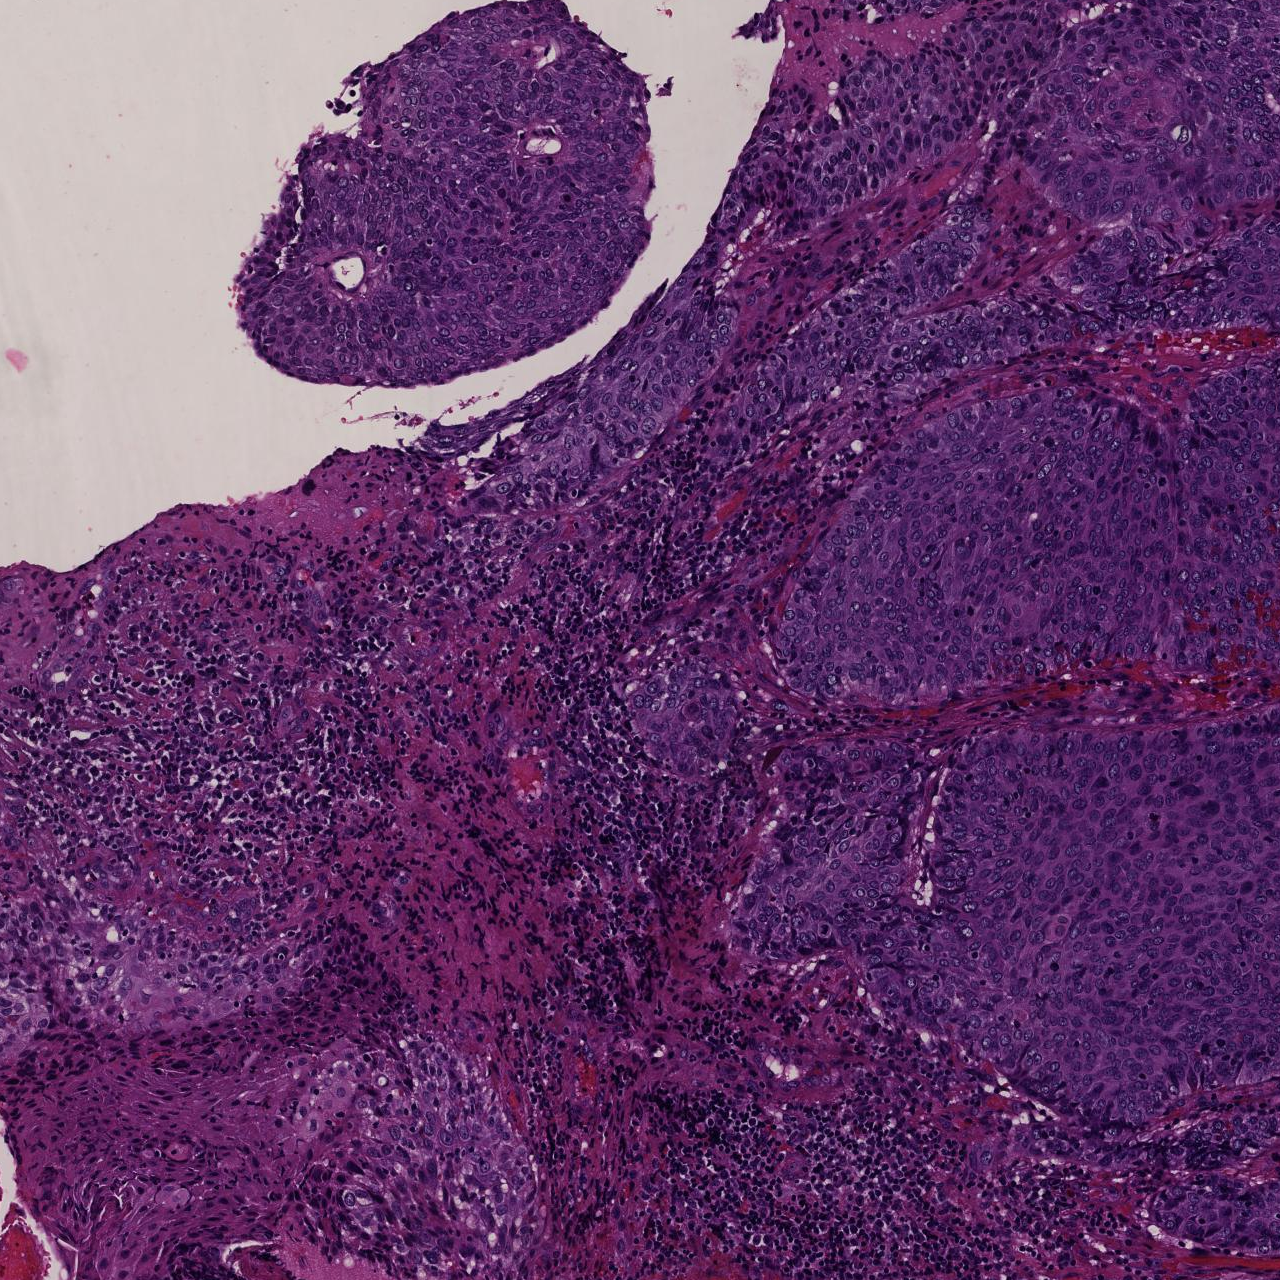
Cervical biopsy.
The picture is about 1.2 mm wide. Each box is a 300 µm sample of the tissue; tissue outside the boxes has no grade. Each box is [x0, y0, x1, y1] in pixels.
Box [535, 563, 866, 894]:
Invasive squamous carcinoma.